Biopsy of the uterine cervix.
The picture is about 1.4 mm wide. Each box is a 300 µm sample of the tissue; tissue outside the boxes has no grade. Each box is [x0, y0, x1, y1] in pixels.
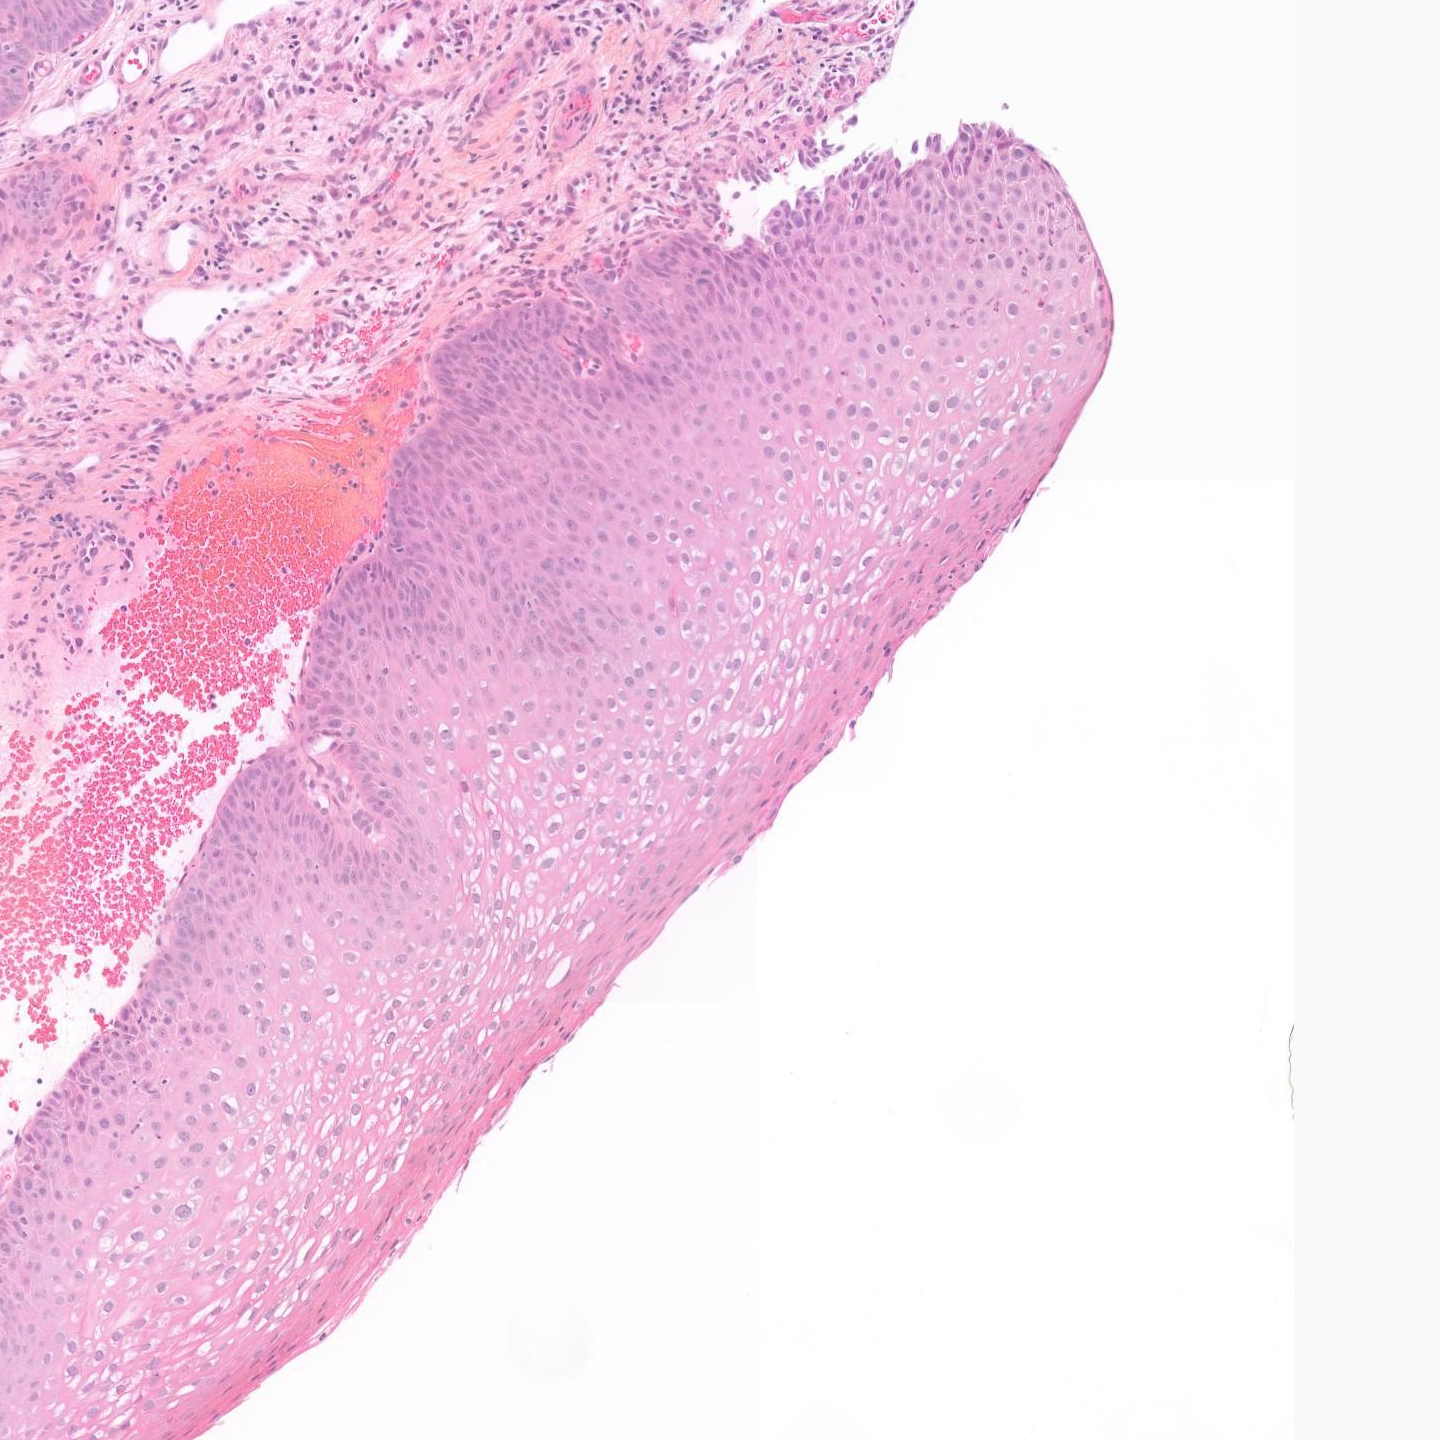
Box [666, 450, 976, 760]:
Low-grade squamous intraepithelial lesion.
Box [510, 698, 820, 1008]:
Low-grade squamous intraepithelial lesion.
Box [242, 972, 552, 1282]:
Low-grade squamous intraepithelial lesion.
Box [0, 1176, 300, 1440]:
Low-grade squamous intraepithelial lesion.